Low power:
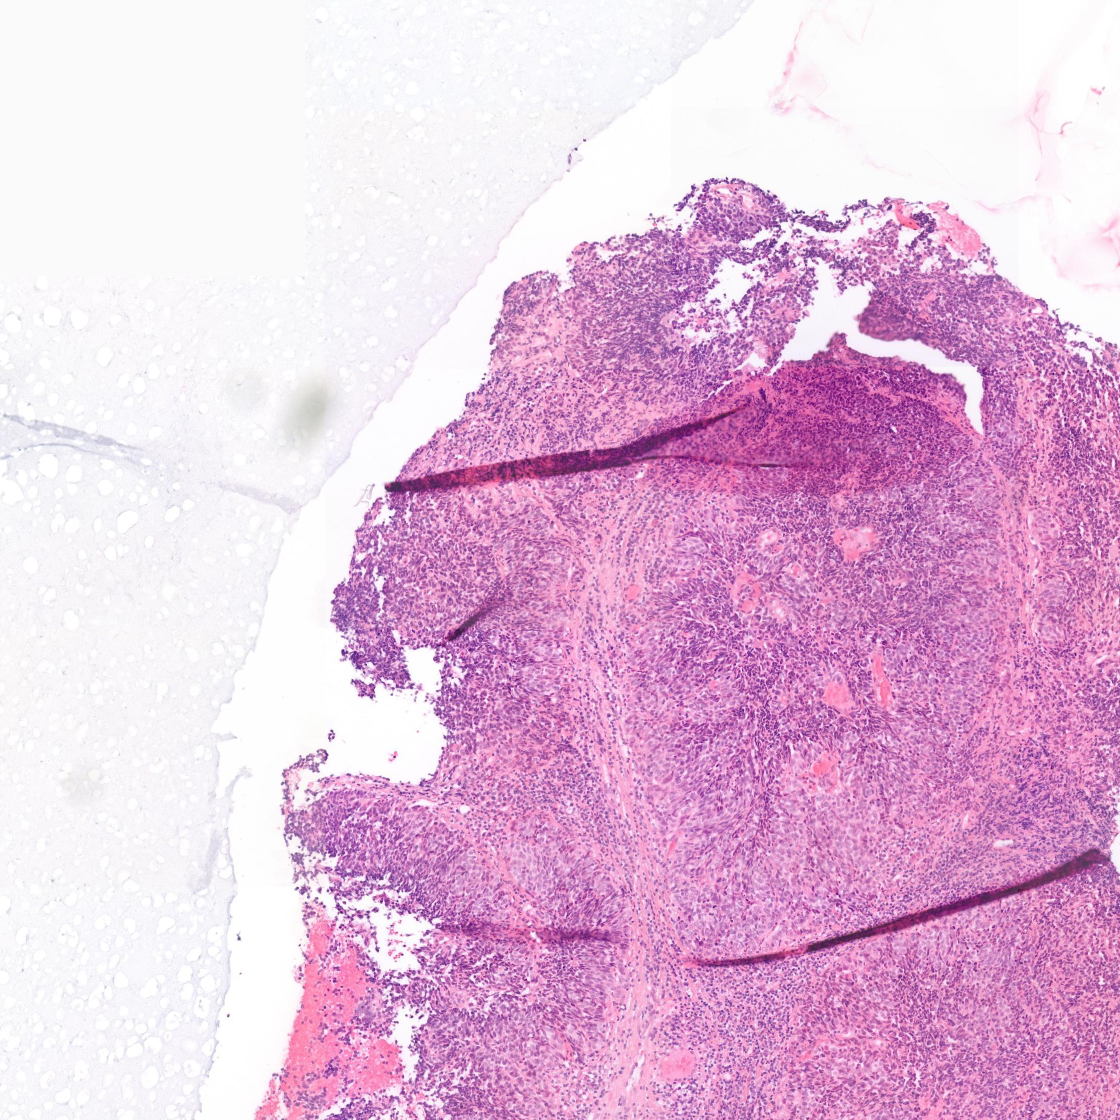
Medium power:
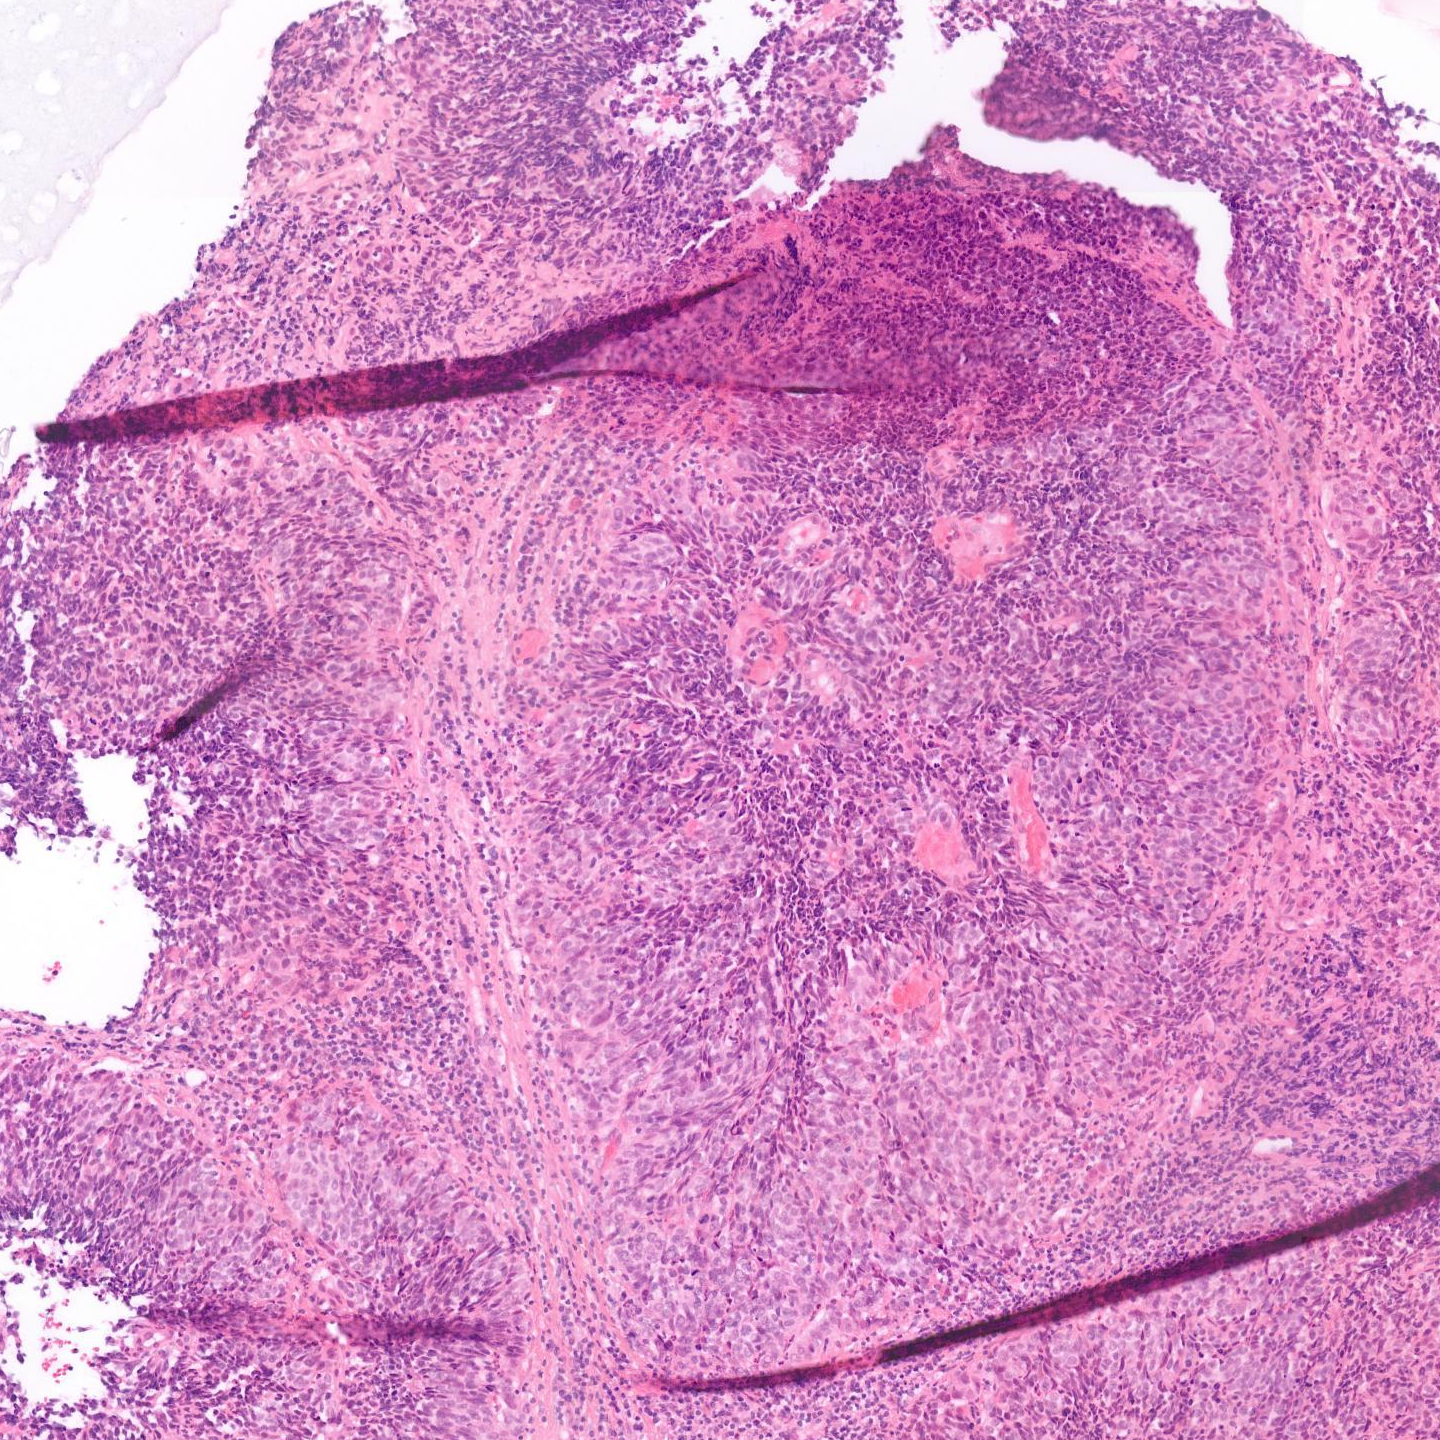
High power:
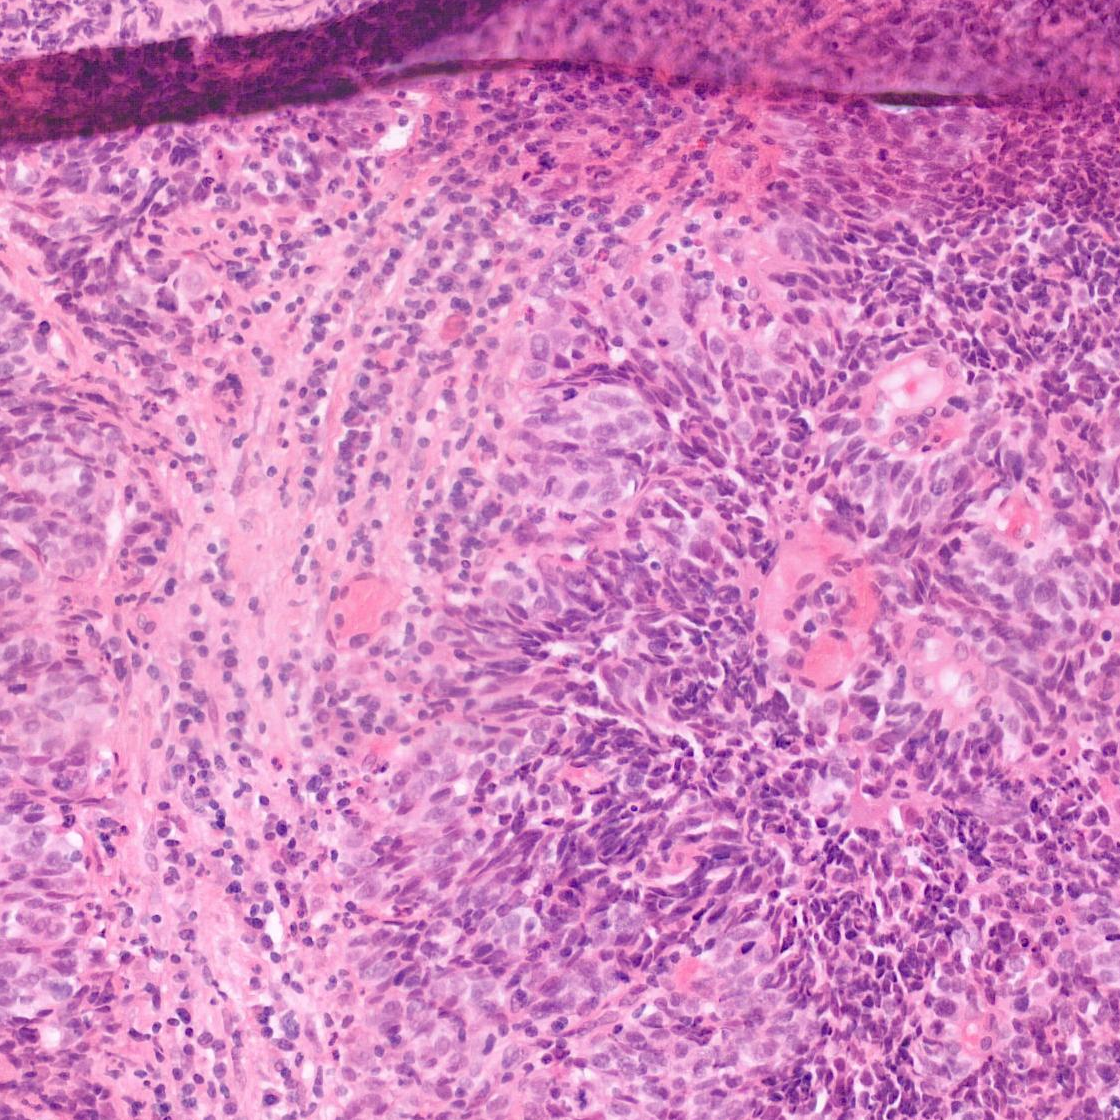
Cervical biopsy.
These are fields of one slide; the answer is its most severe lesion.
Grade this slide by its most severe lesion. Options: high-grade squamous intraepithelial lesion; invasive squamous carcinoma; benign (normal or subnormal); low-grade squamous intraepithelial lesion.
Invasive squamous carcinoma.